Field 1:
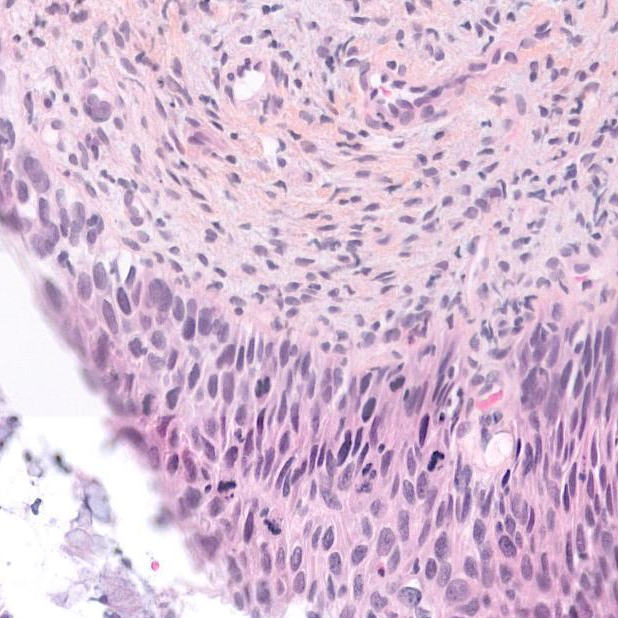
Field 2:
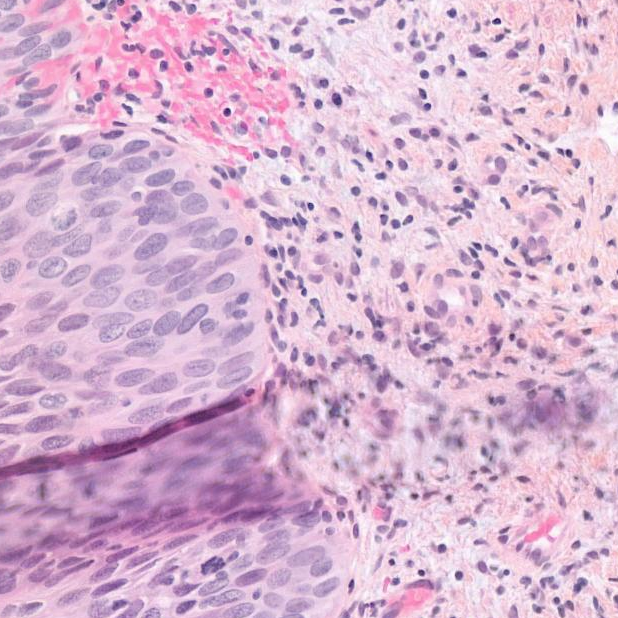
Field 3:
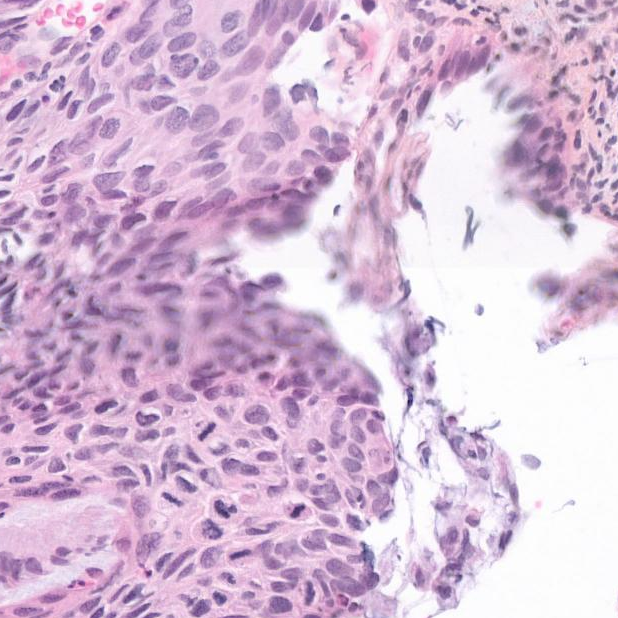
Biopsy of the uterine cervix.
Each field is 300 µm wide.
Field 1: high-grade squamous intraepithelial lesion.
Field 2: high-grade squamous intraepithelial lesion.
Field 3: high-grade squamous intraepithelial lesion.